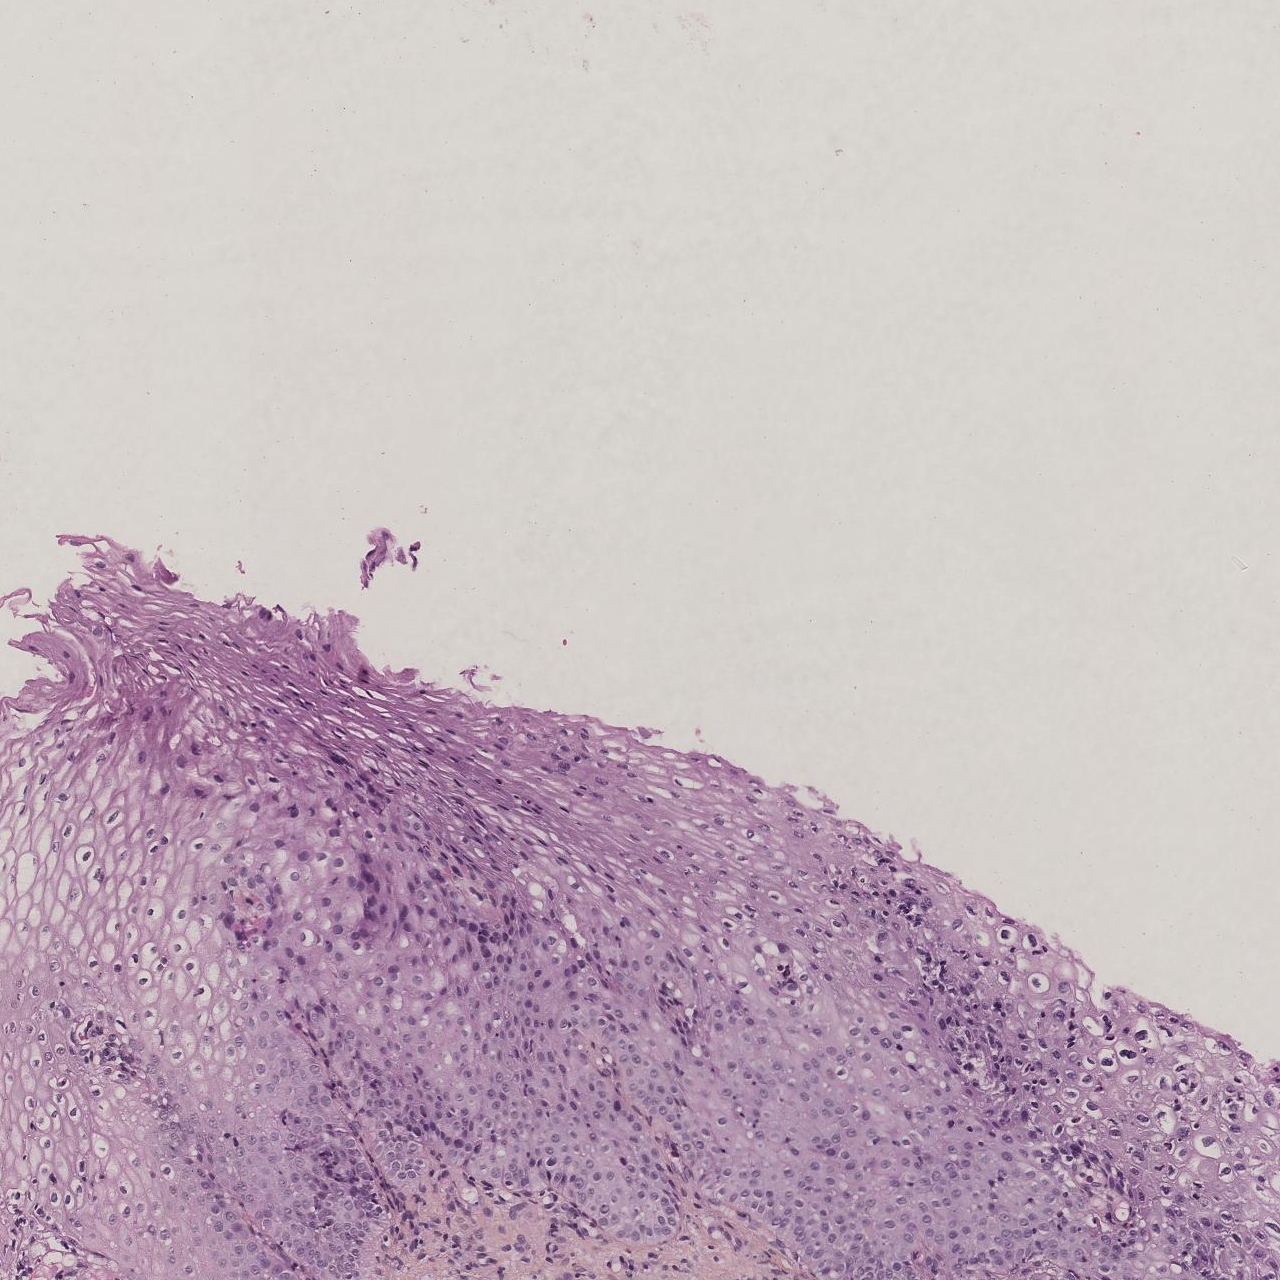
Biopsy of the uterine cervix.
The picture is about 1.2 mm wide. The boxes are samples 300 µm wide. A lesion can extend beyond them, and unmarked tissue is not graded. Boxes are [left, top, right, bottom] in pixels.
Low-grade squamous intraepithelial lesion: [150, 652, 481, 983]; [706, 818, 1037, 1149]